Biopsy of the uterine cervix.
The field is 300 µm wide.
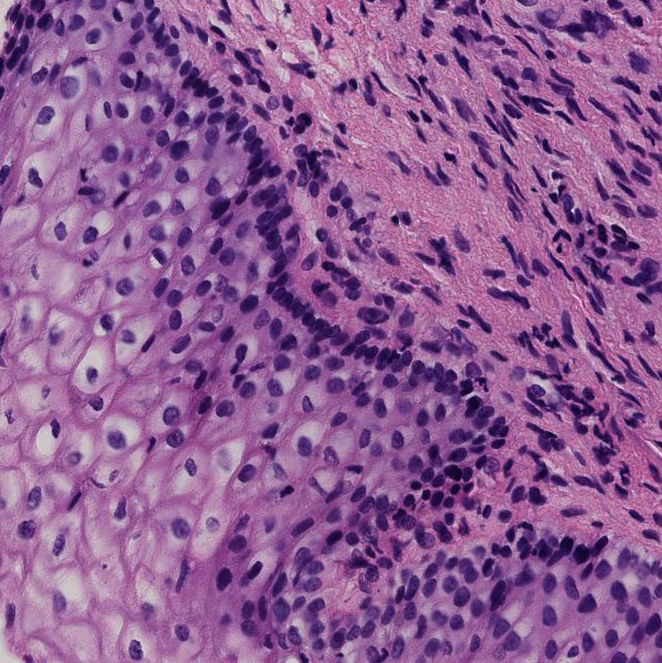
Benign (normal or subnormal).